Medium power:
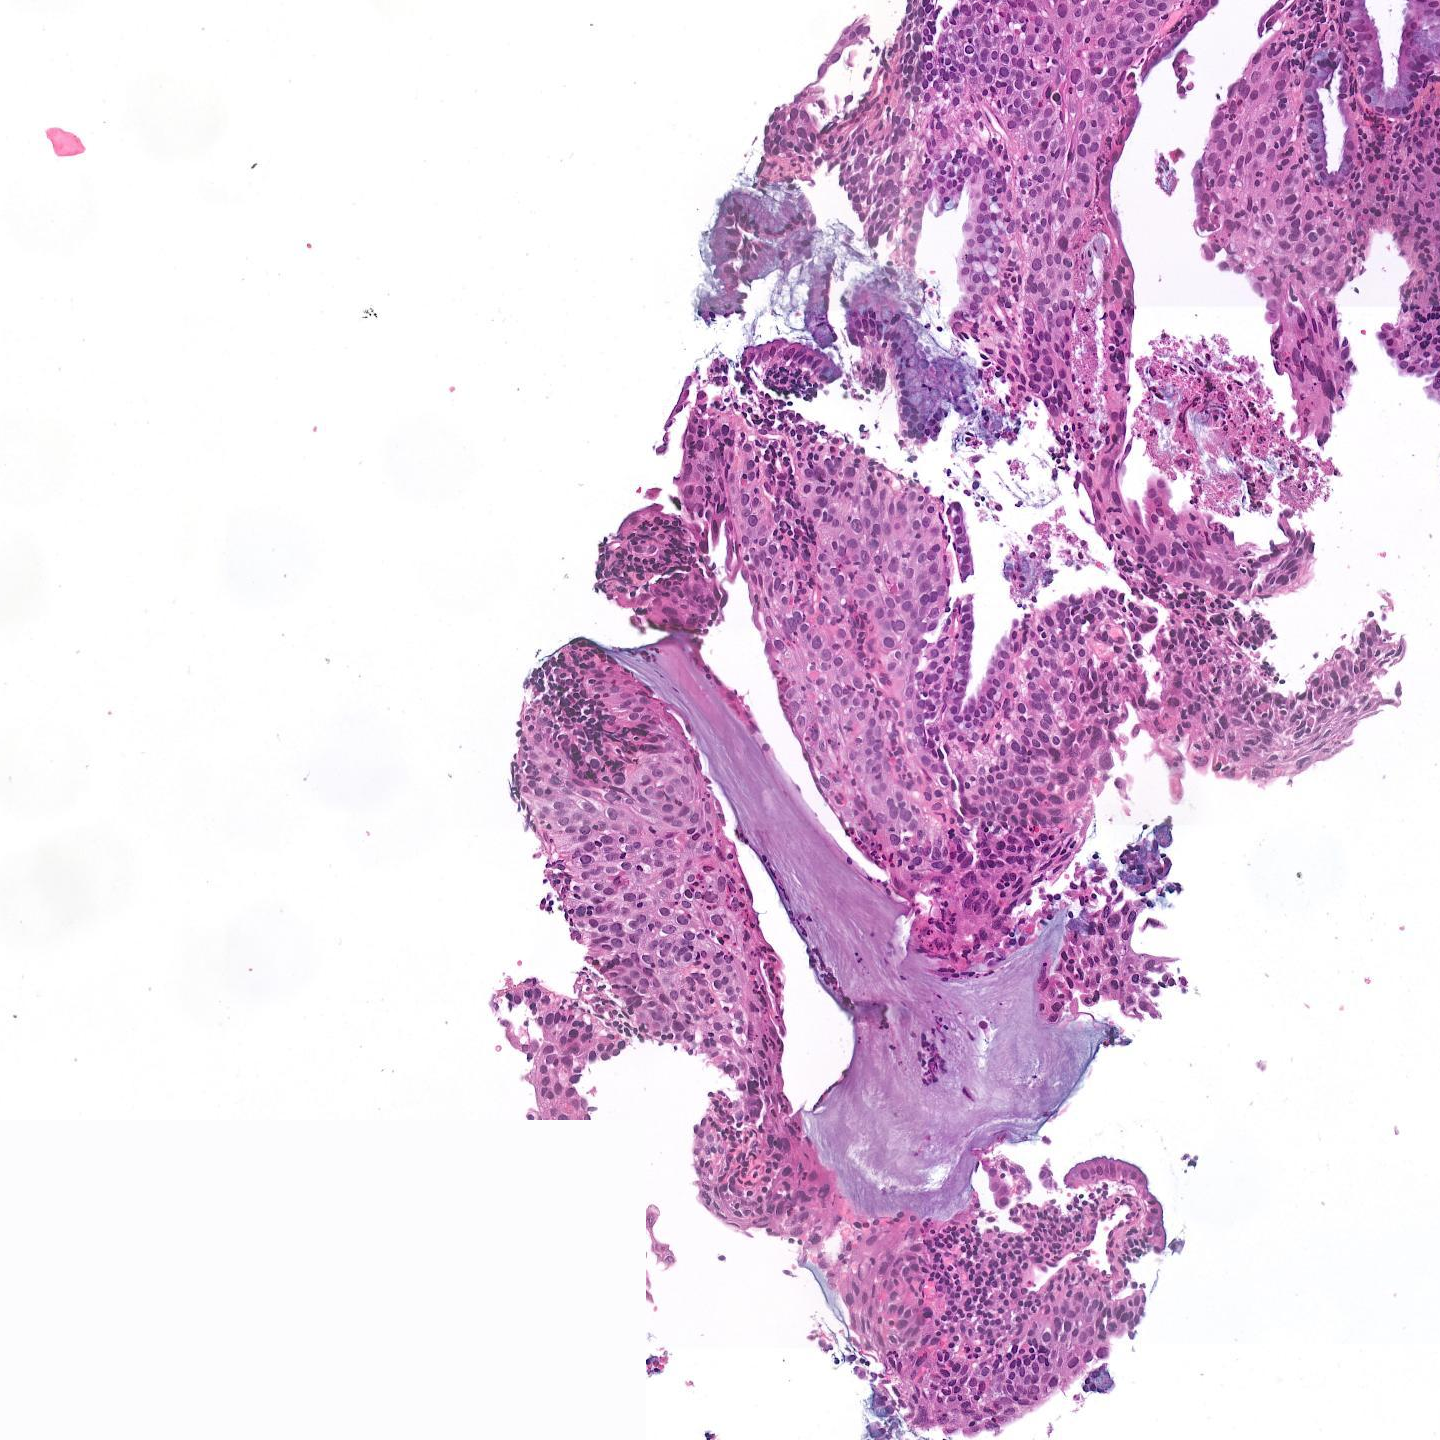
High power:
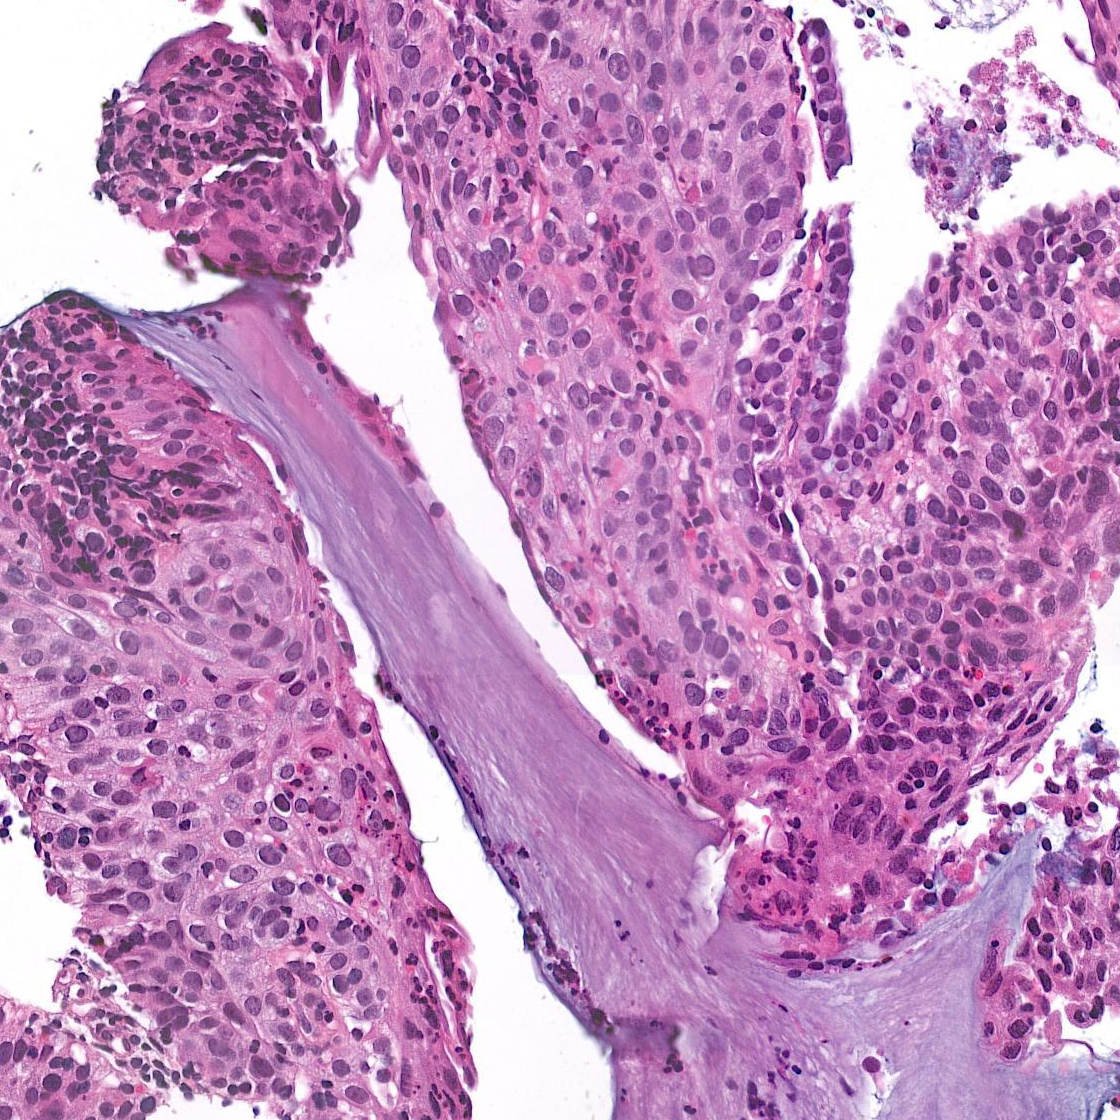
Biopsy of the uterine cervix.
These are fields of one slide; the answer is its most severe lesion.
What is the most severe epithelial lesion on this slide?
Most severe finding on the slide: HSIL (high-grade squamous intraepithelial lesion).